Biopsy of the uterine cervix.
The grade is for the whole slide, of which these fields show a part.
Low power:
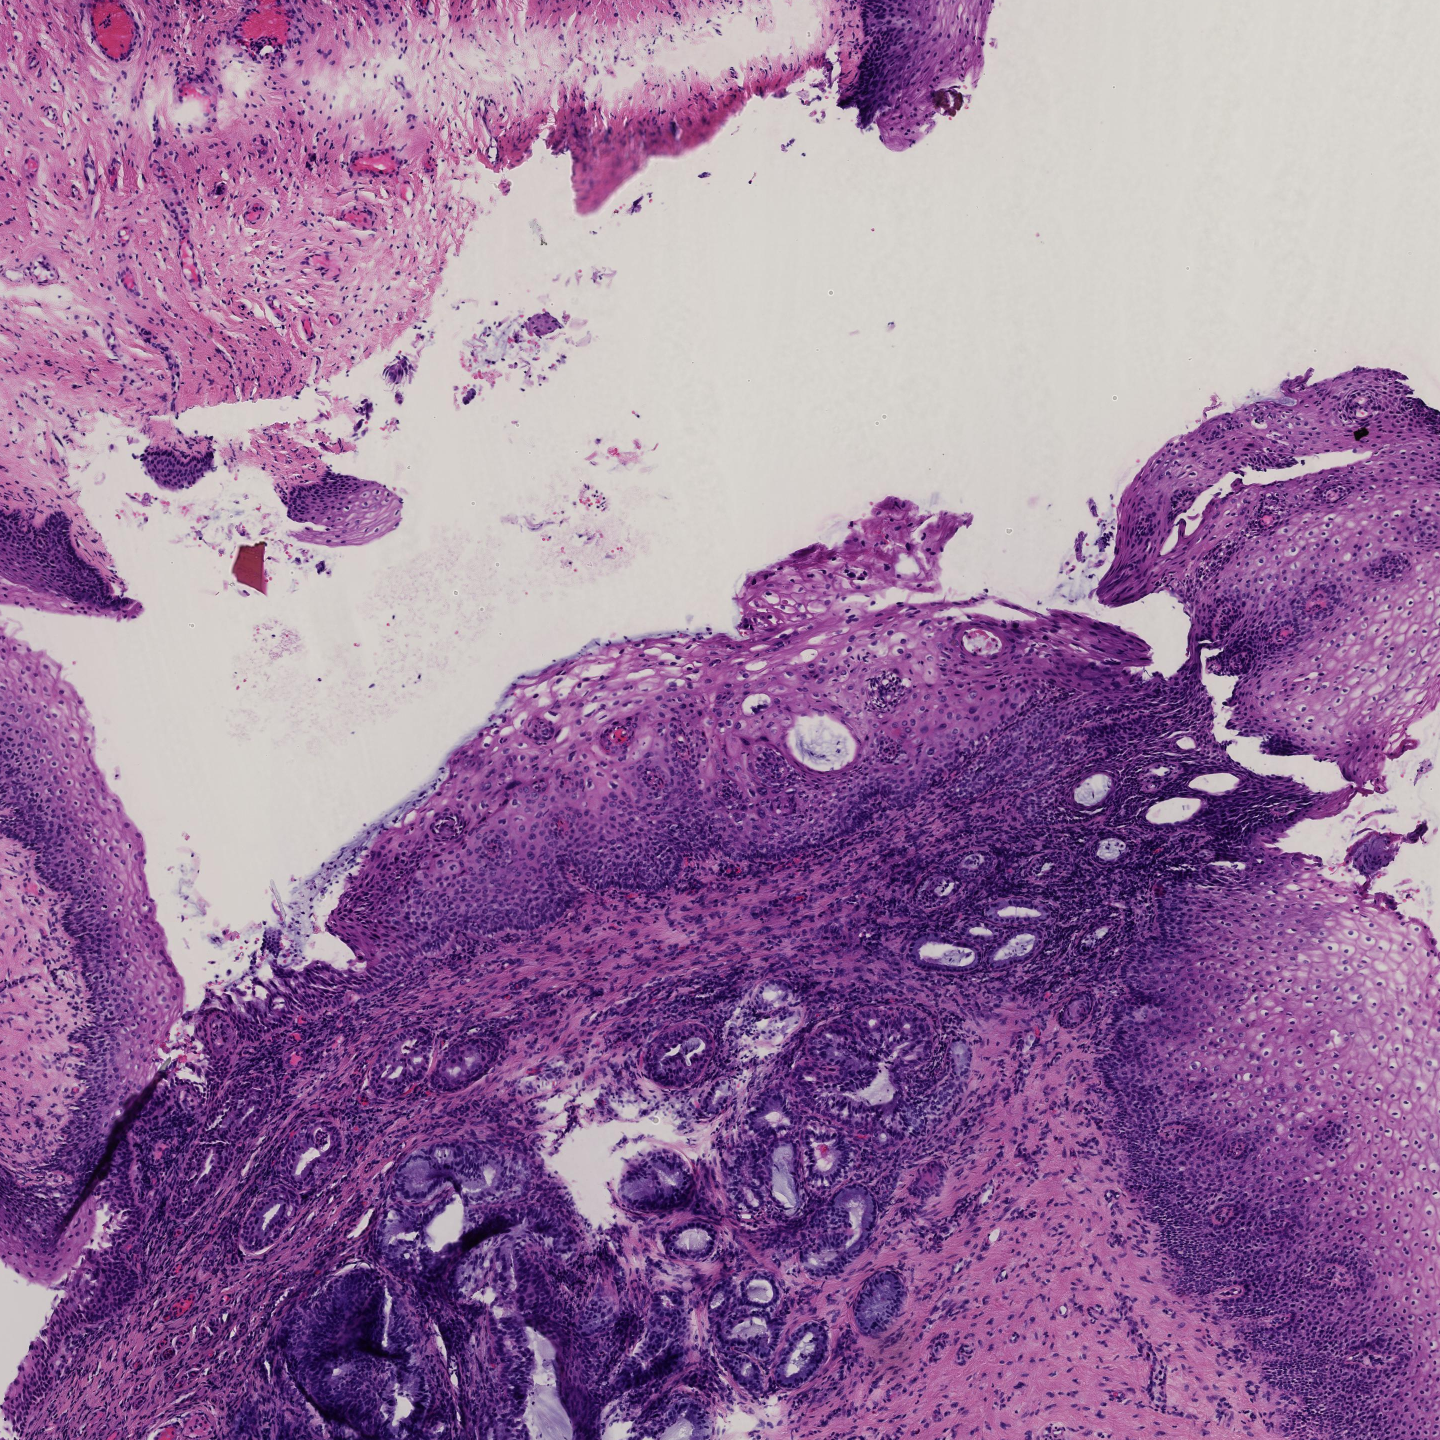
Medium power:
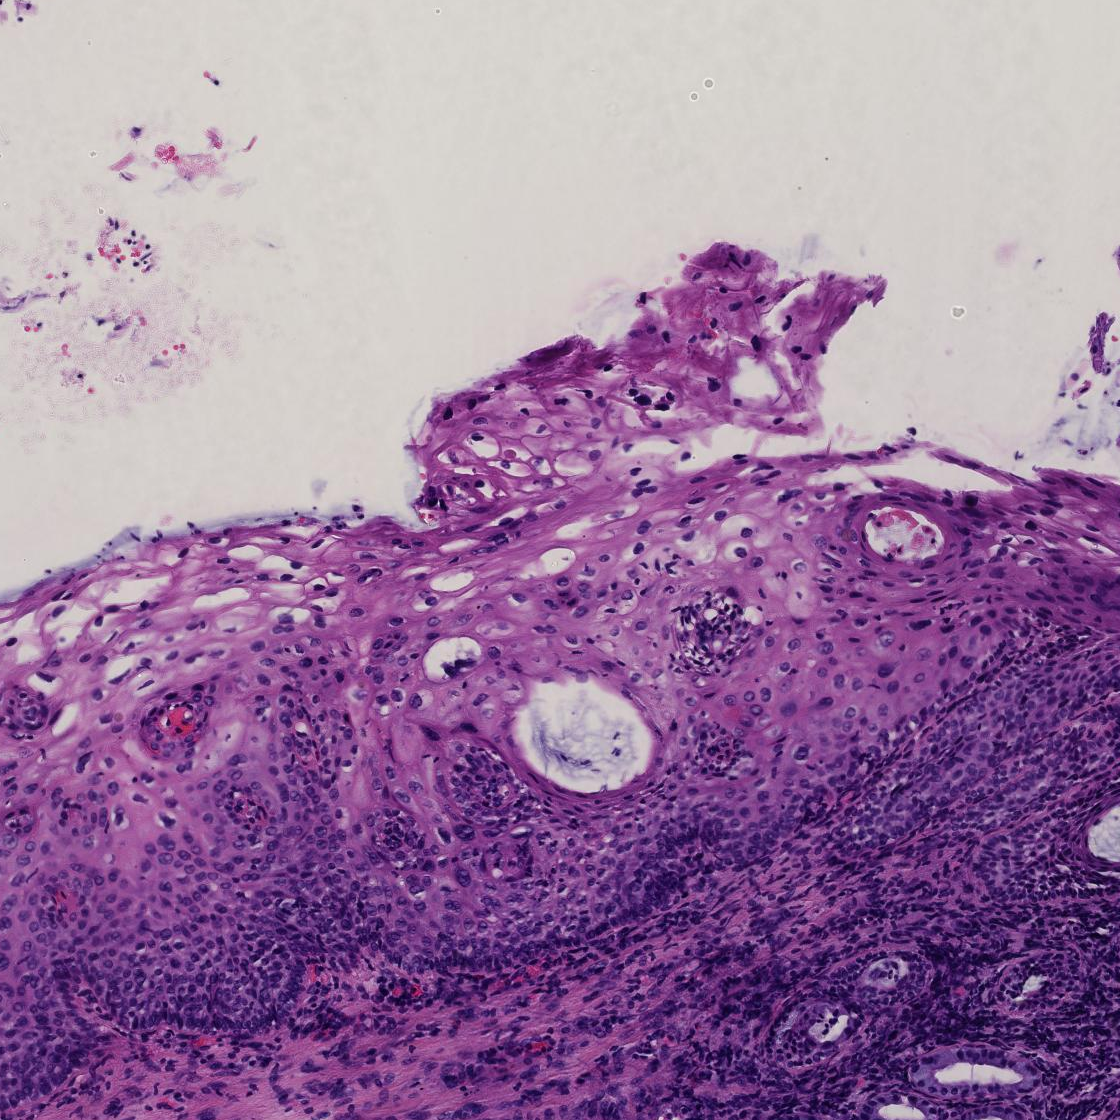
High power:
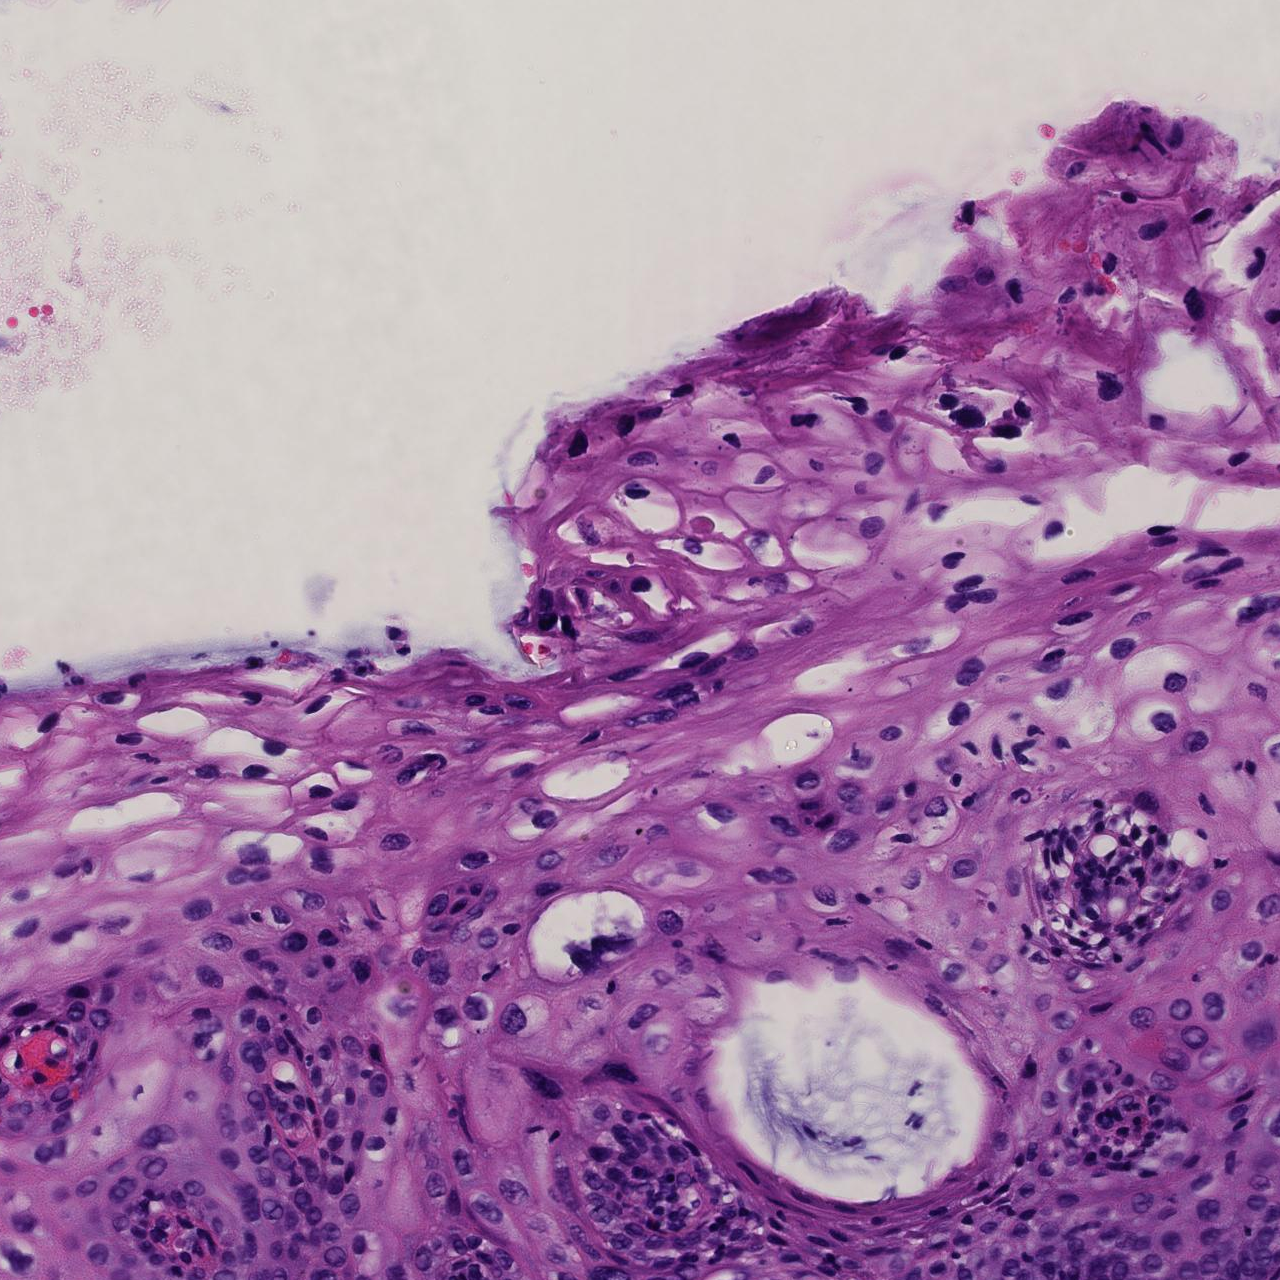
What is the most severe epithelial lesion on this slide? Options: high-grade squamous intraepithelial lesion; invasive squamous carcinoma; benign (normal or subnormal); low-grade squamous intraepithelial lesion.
Low-grade squamous intraepithelial lesion.